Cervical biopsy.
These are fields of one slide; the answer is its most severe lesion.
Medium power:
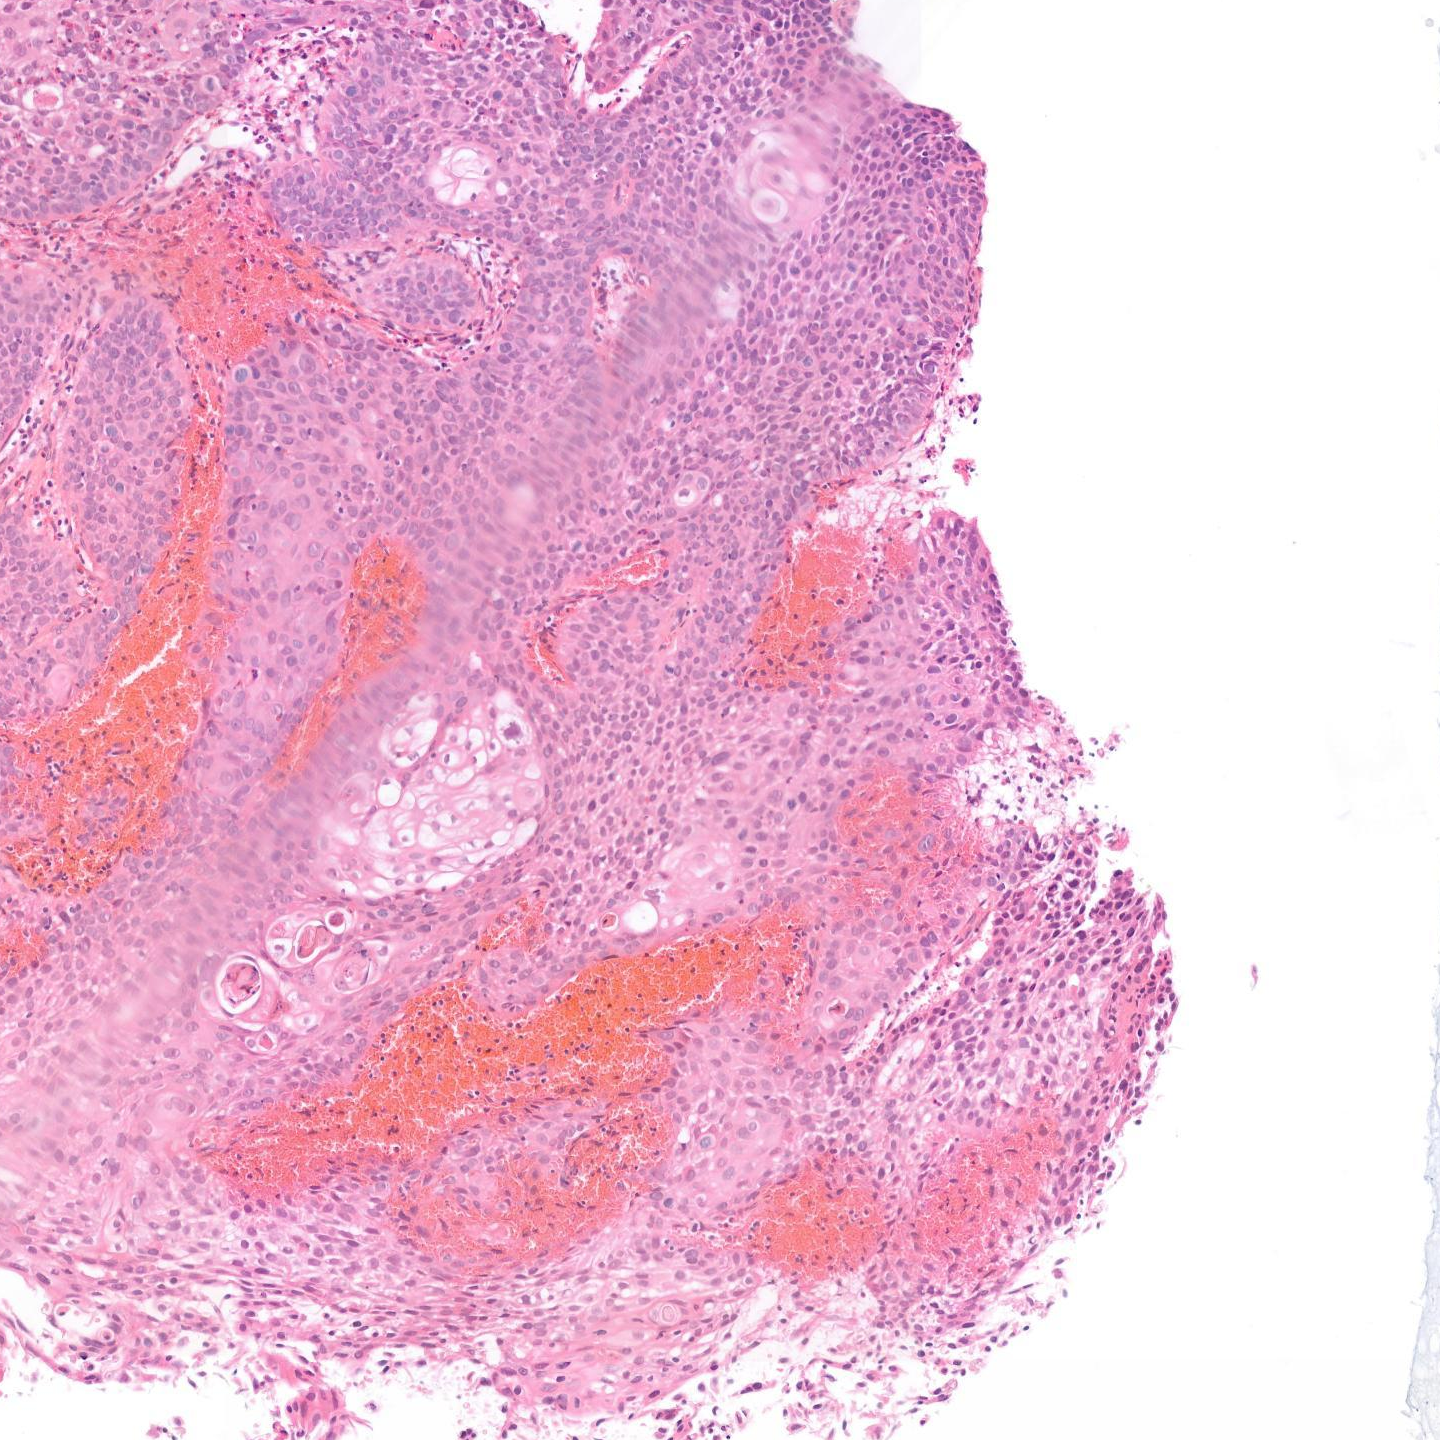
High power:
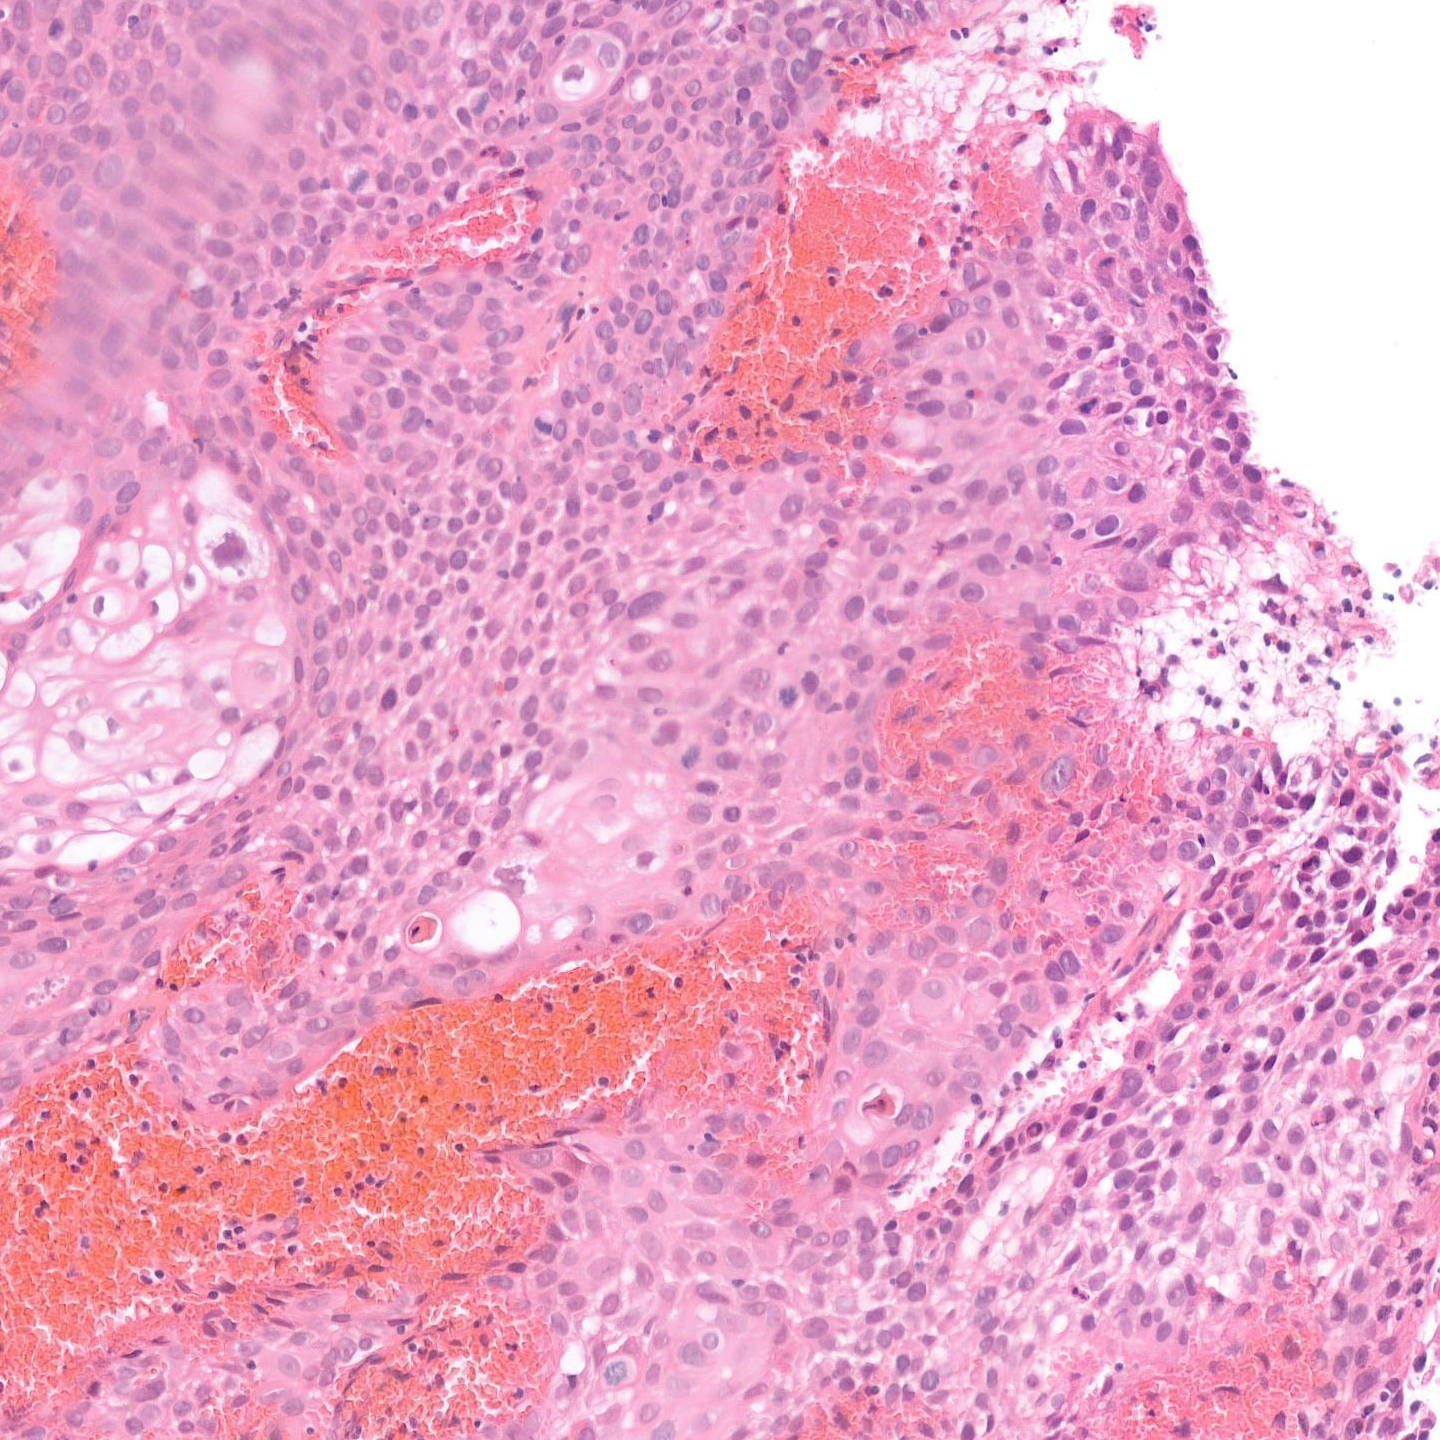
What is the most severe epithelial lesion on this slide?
Invasive cancer (squamous carcinoma).